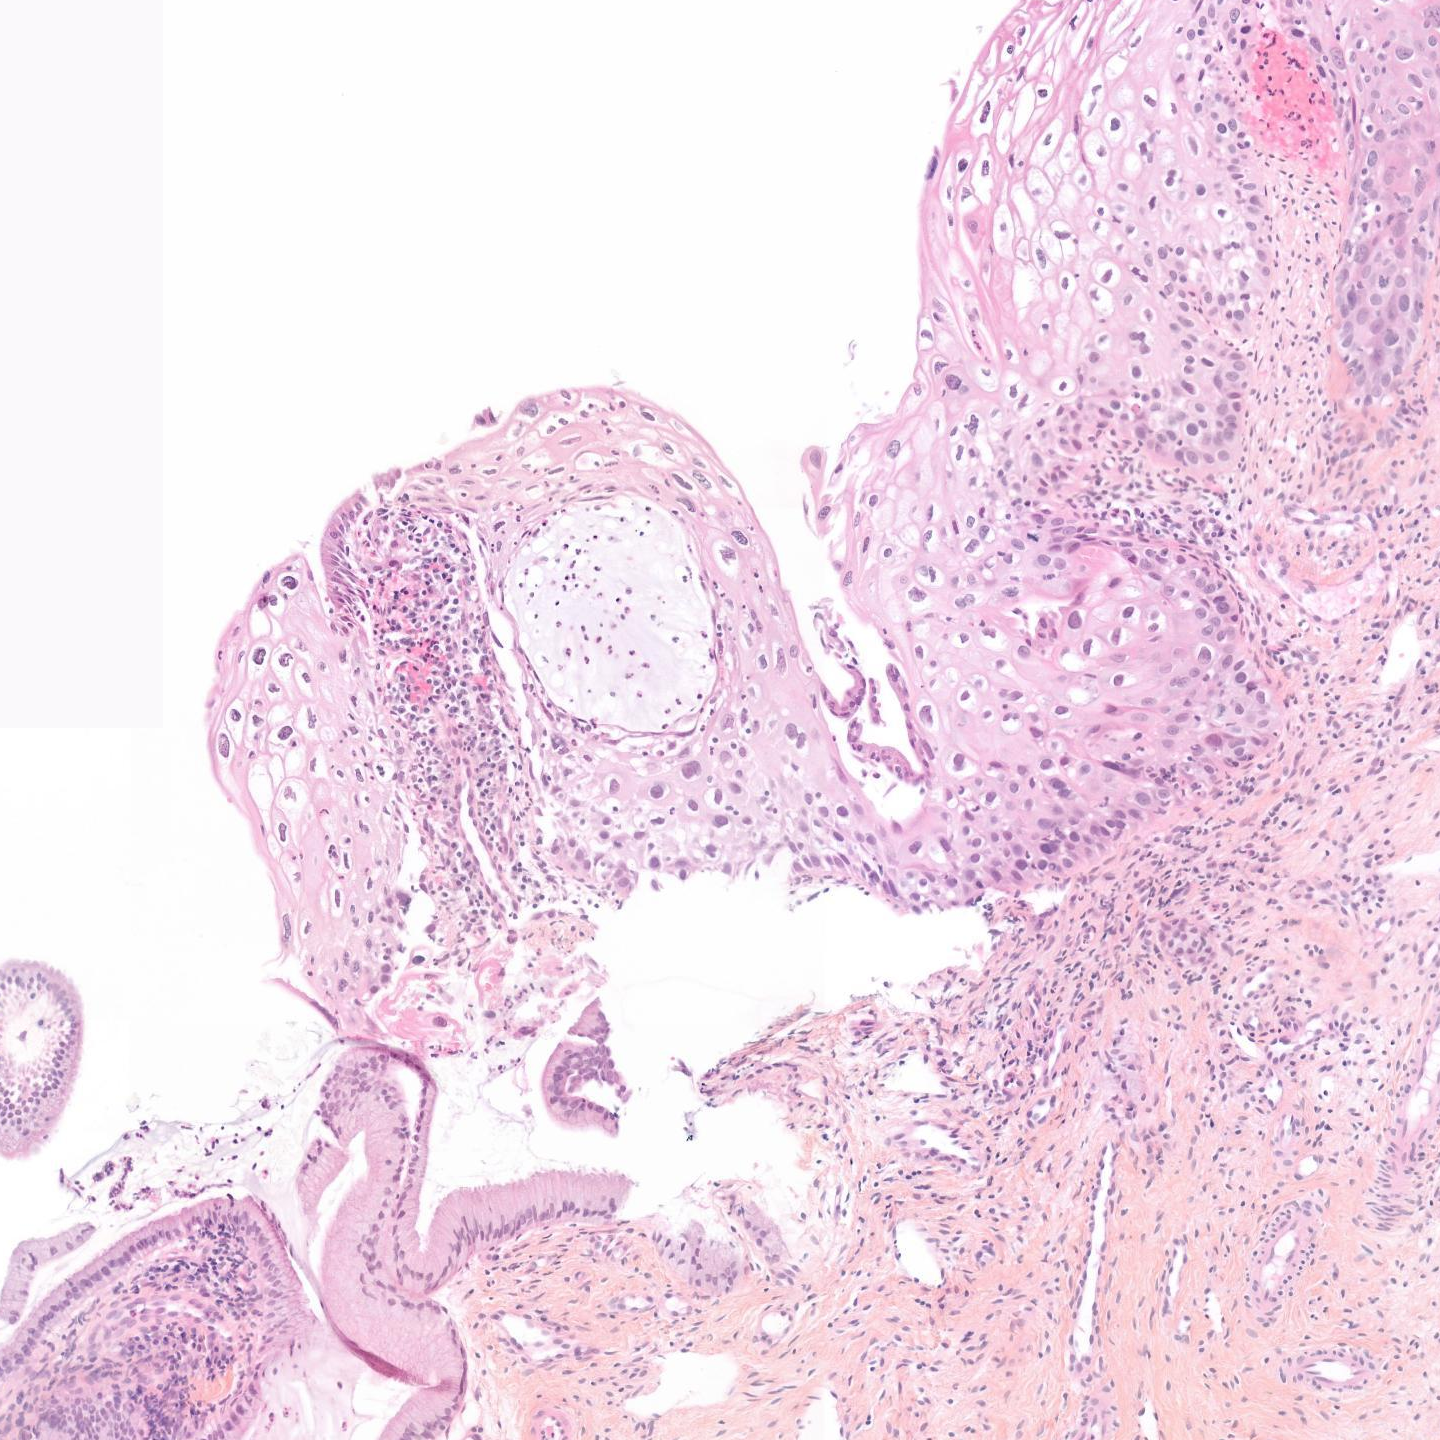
Cervical biopsy.
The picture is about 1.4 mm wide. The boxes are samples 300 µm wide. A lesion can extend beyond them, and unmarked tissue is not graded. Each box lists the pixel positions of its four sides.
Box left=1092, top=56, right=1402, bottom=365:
LSIL (low-grade squamous intraepithelial lesion).
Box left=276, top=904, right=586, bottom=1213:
LSIL (low-grade squamous intraepithelial lesion).
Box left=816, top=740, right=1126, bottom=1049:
LSIL (low-grade squamous intraepithelial lesion).
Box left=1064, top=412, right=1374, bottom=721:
LSIL (low-grade squamous intraepithelial lesion).